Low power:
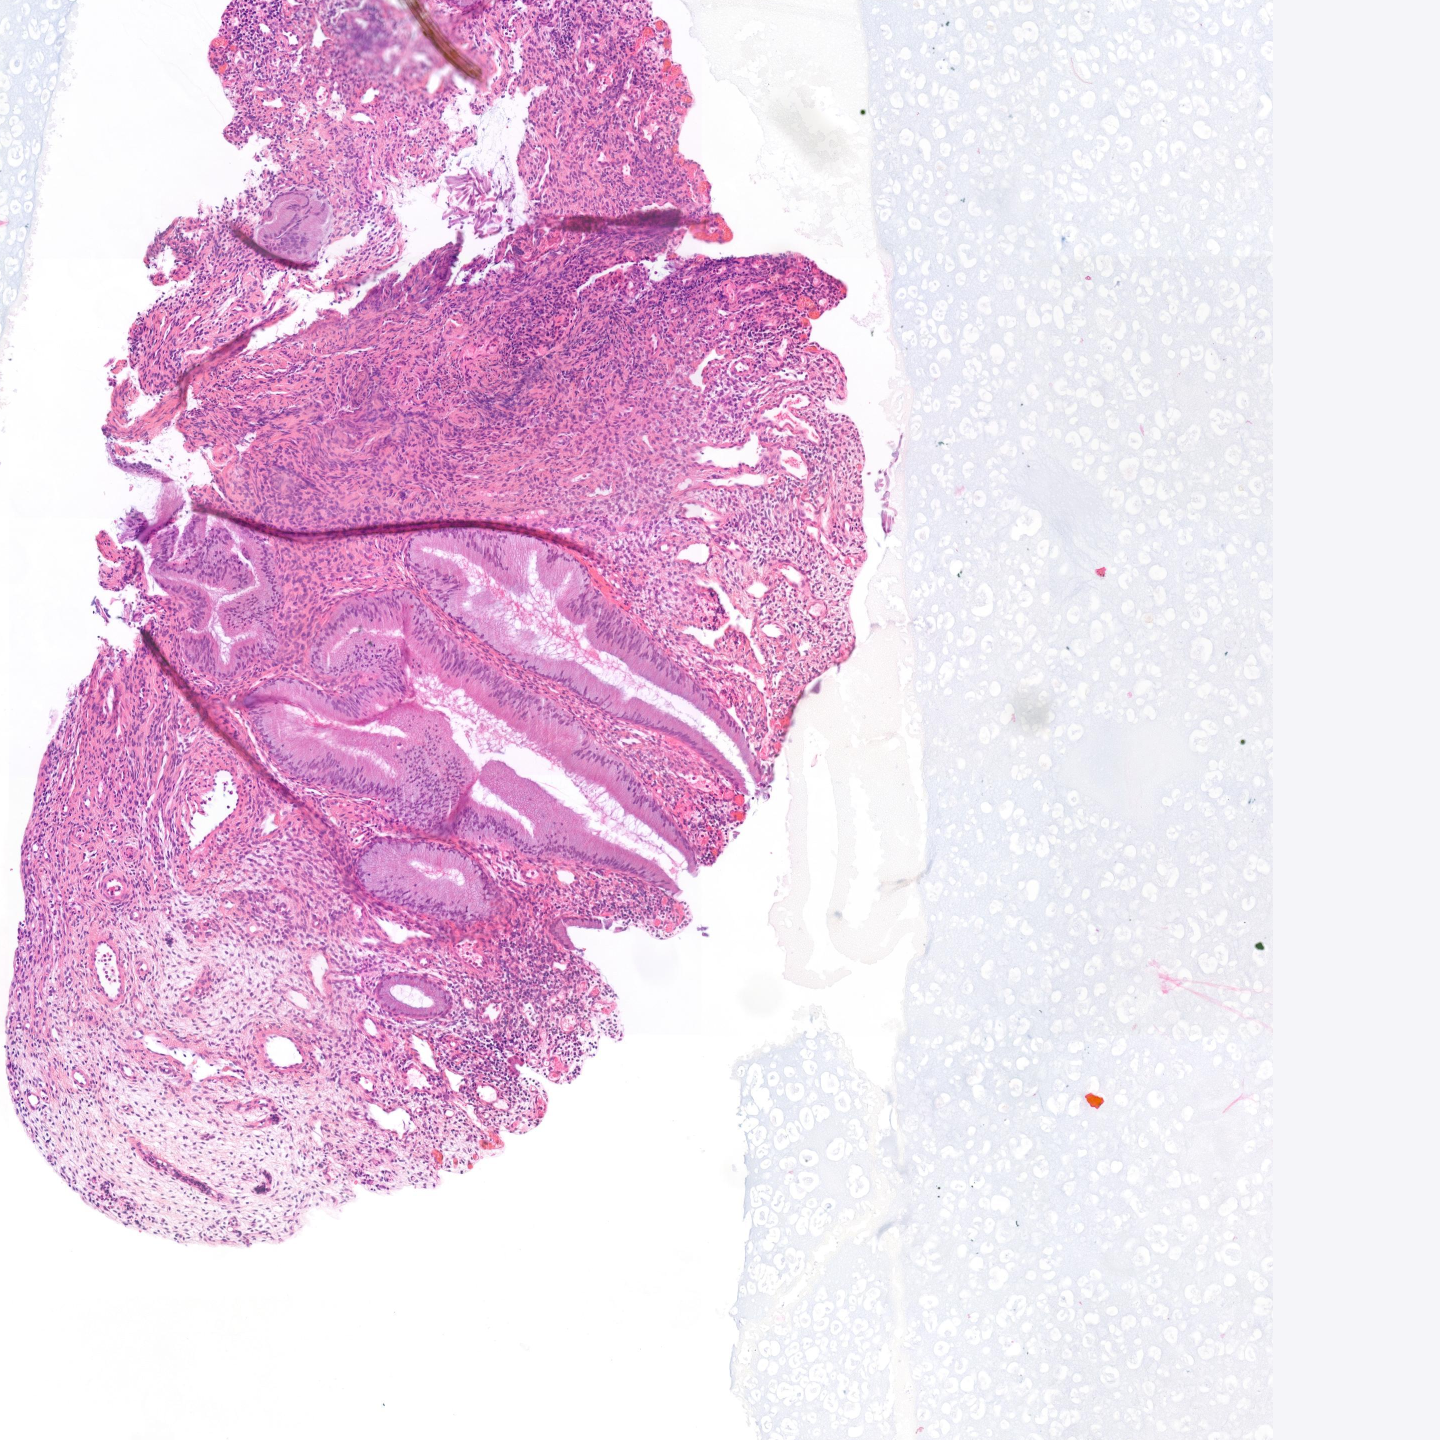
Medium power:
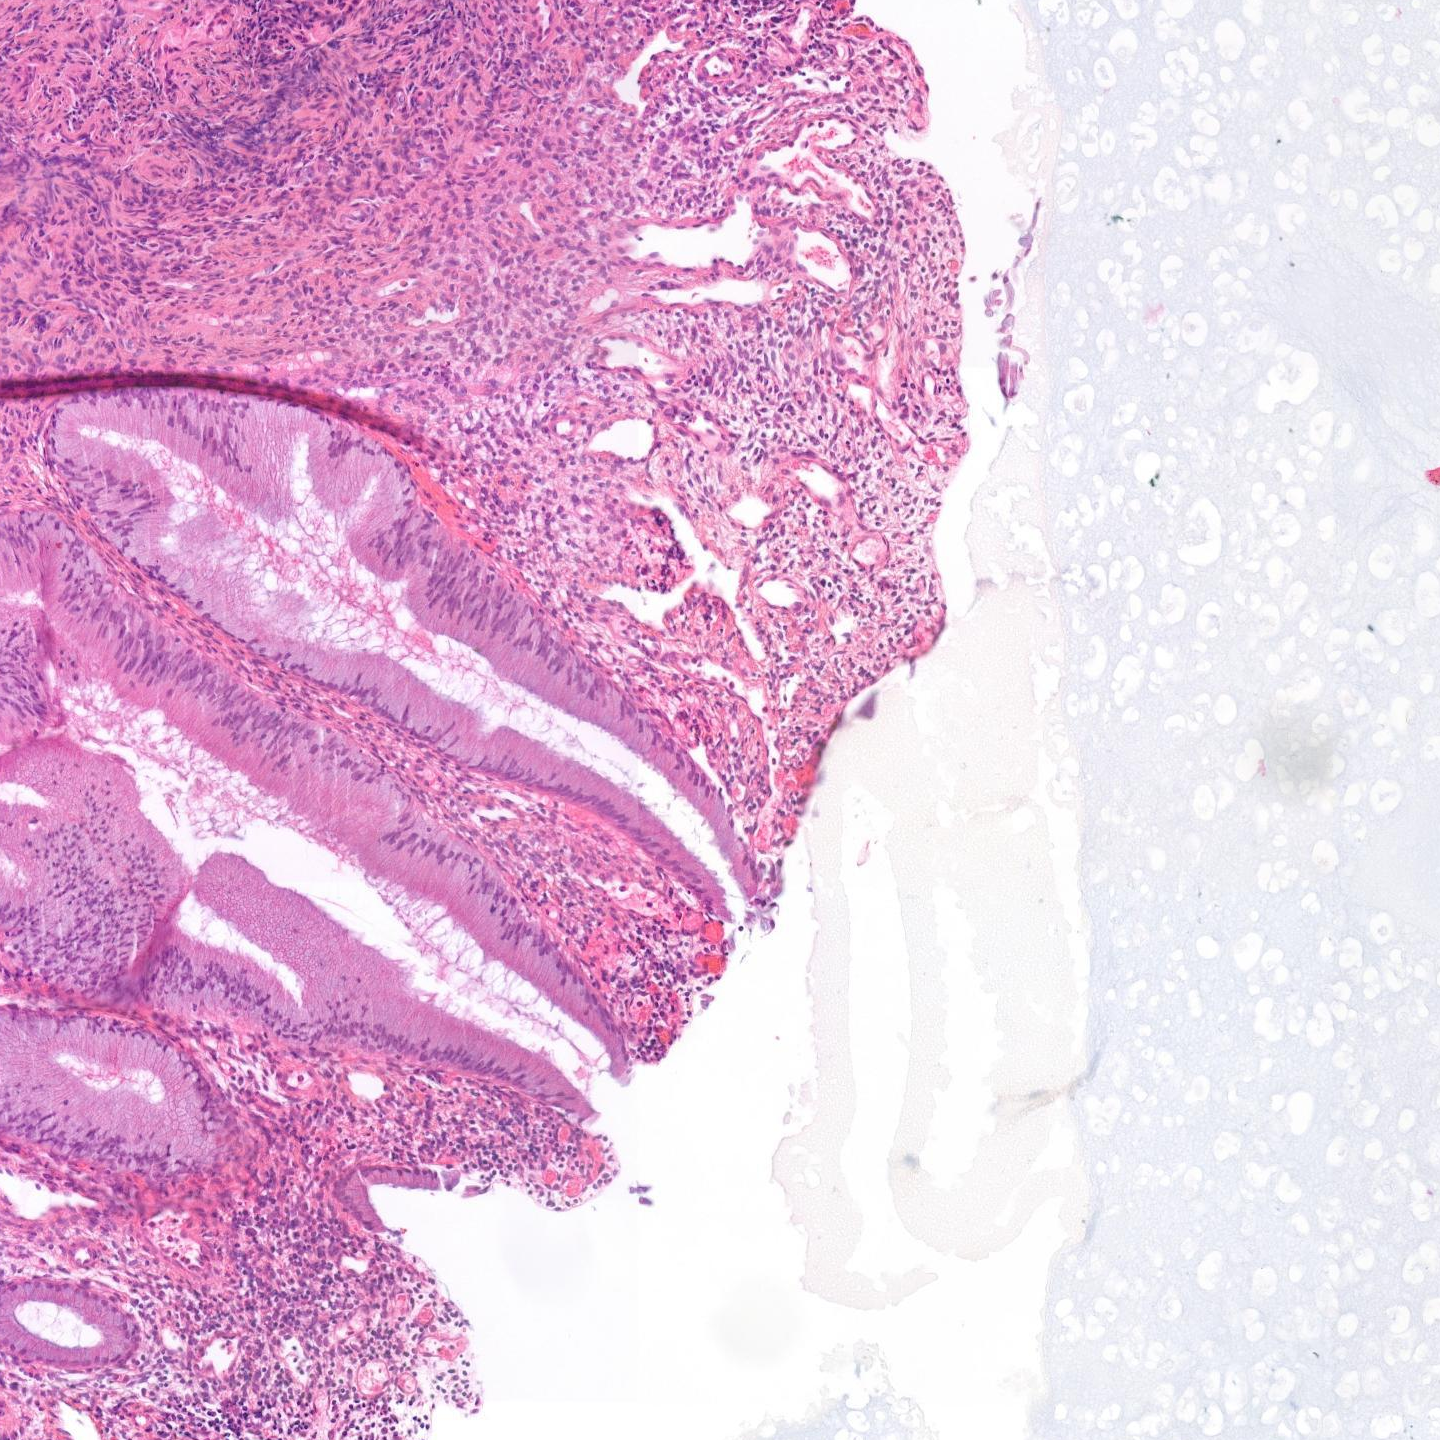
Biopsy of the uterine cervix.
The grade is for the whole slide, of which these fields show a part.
Benign (normal or subnormal).